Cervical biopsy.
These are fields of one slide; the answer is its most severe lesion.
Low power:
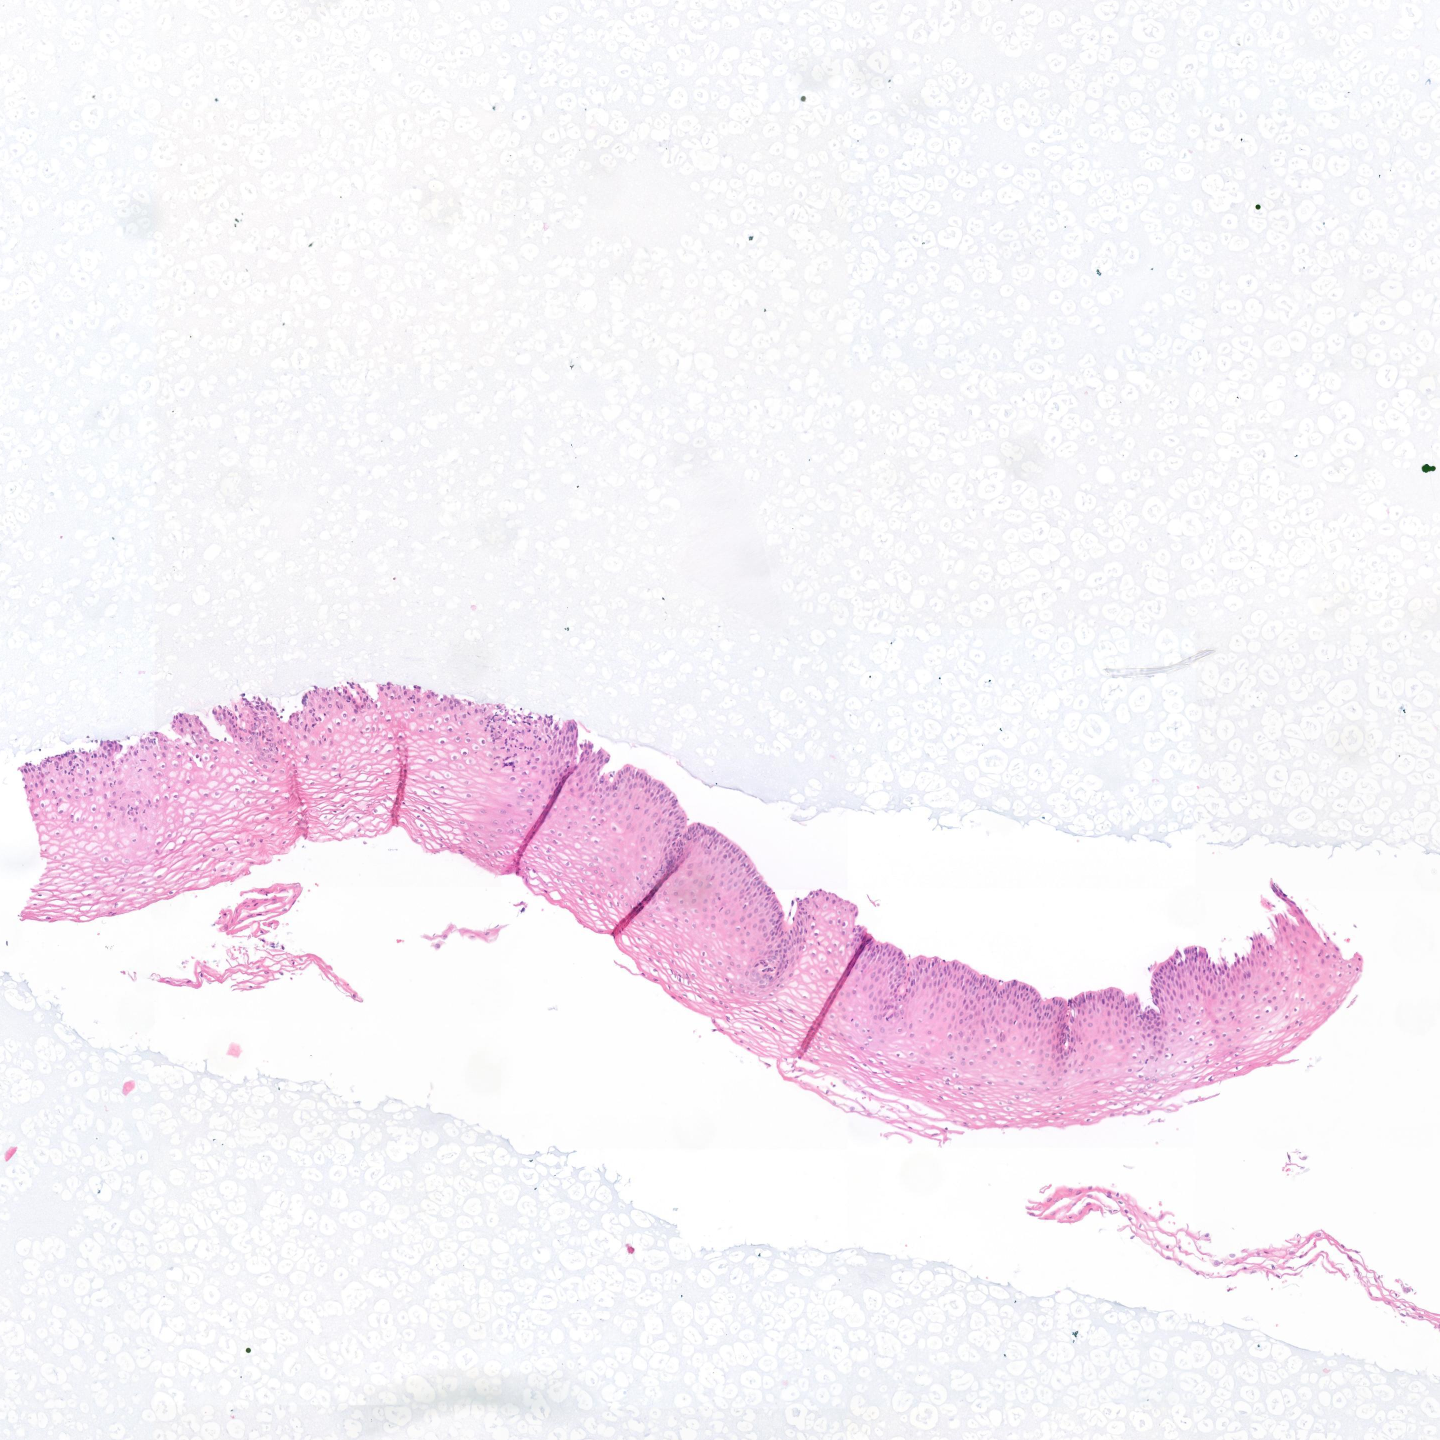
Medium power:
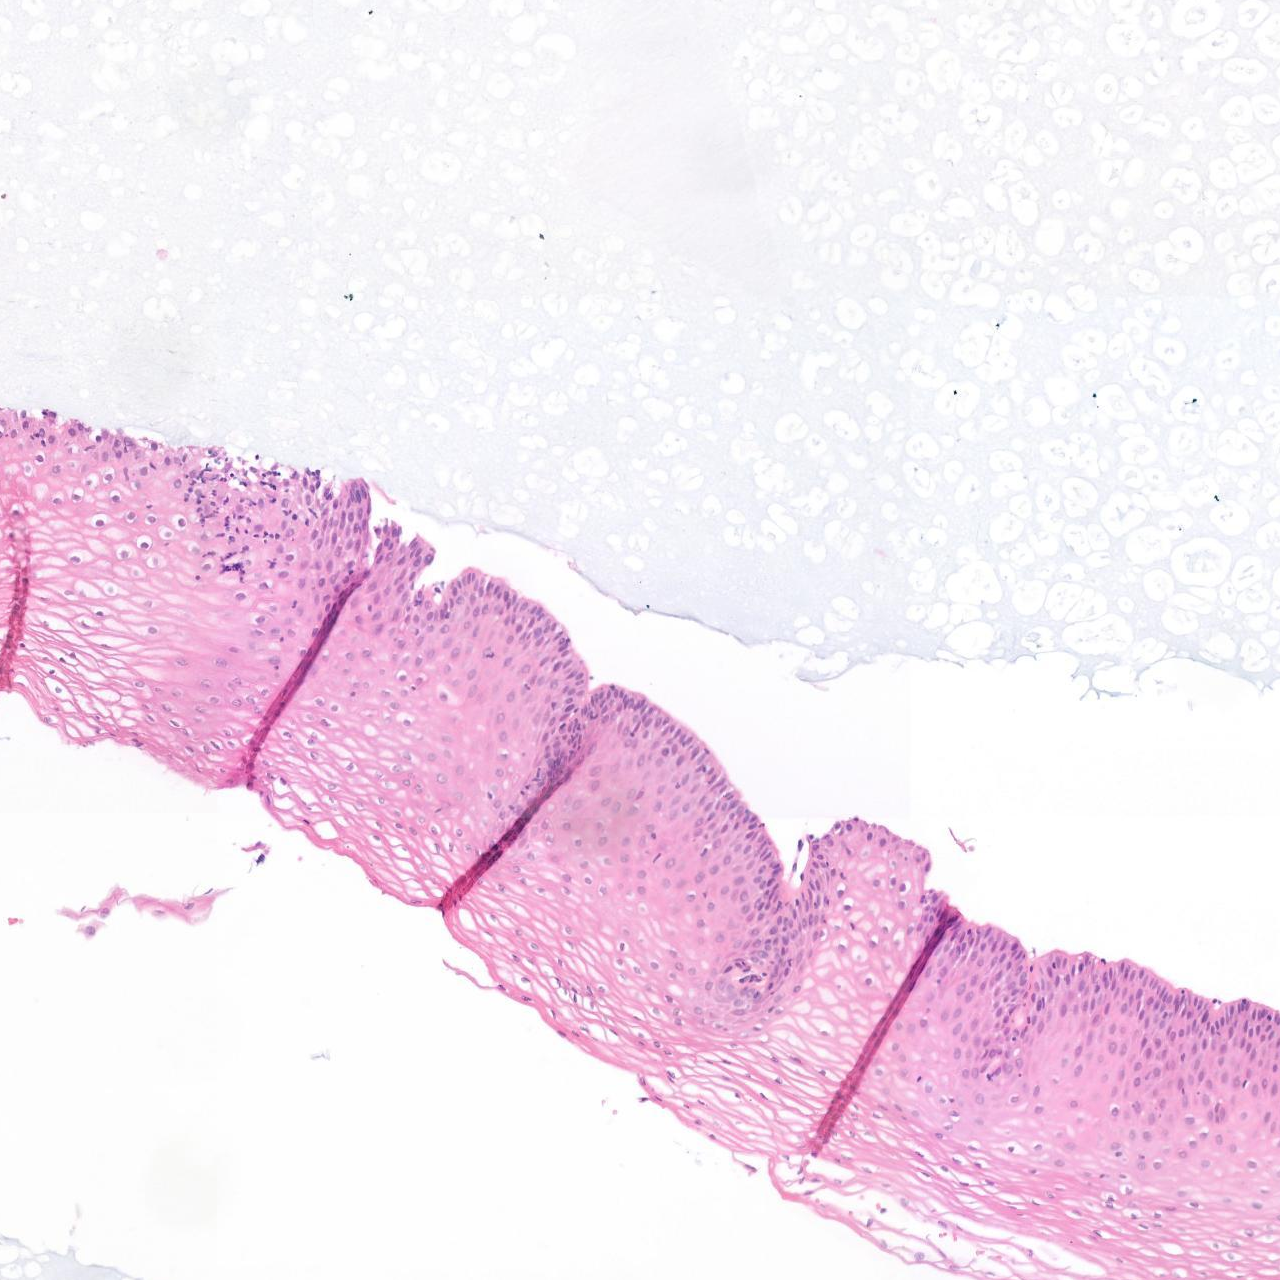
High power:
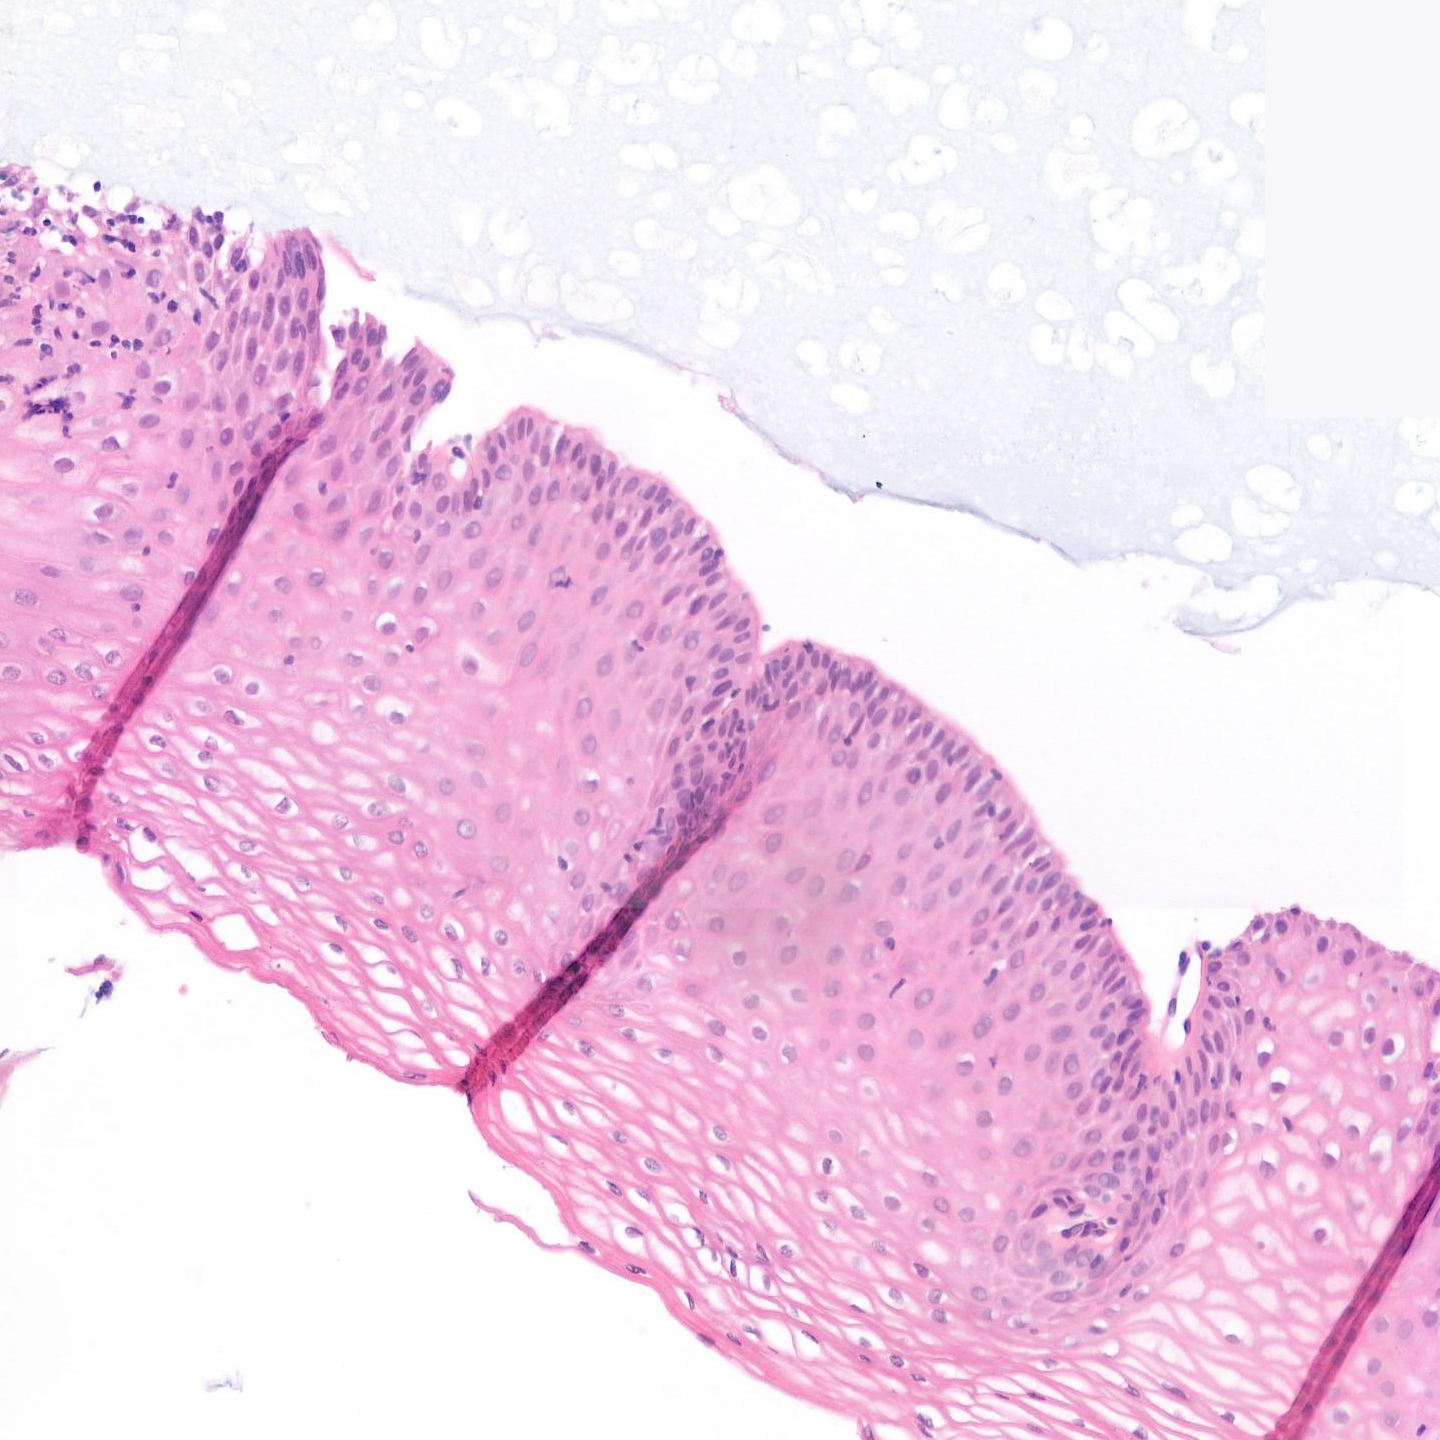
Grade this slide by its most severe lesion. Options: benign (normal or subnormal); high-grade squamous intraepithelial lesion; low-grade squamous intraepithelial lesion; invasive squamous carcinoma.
Benign (normal or subnormal).